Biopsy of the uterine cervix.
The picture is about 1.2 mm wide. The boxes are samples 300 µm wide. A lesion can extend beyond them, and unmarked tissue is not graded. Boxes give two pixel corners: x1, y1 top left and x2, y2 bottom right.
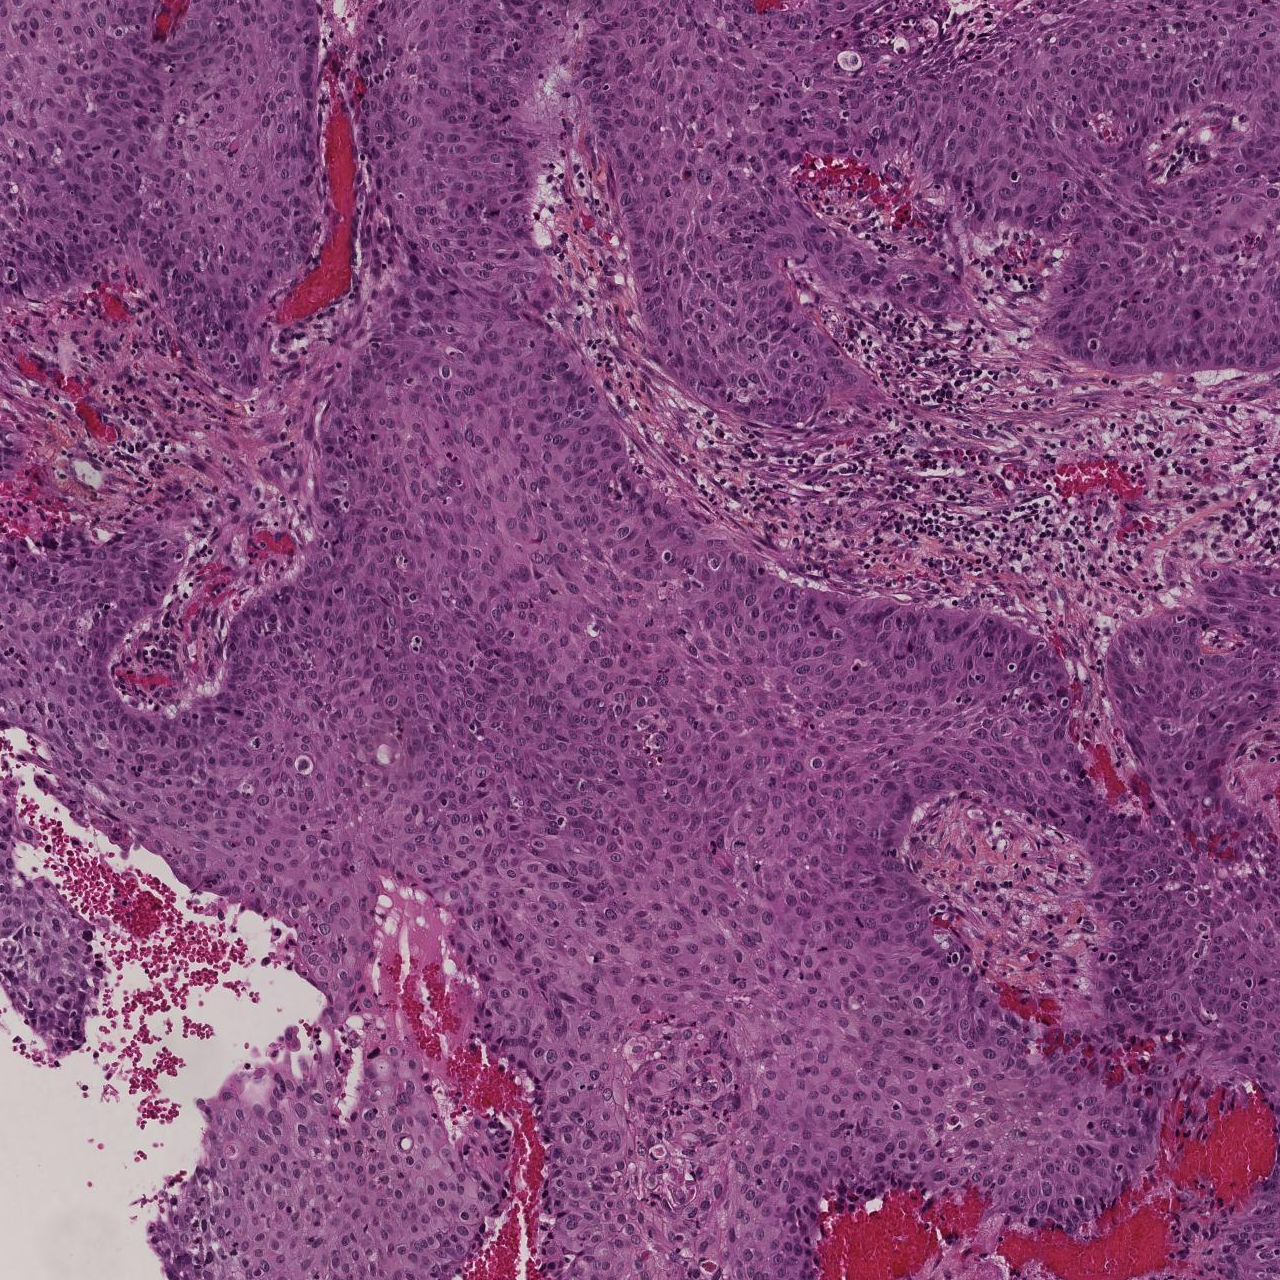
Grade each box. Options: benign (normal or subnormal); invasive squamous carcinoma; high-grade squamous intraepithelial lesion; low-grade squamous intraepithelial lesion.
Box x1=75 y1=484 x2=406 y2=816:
Invasive squamous carcinoma.
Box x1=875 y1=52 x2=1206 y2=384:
Invasive squamous carcinoma.